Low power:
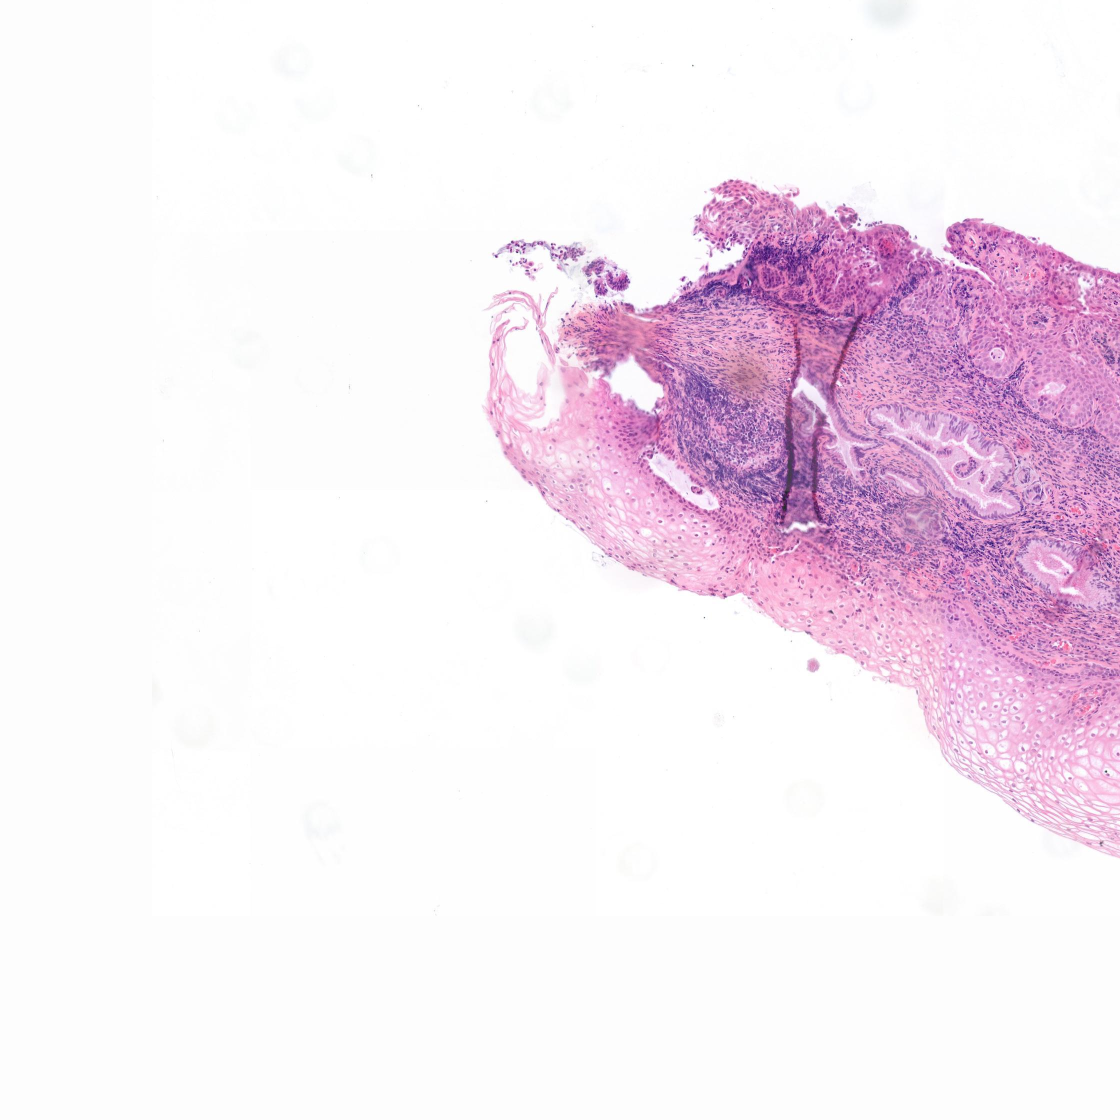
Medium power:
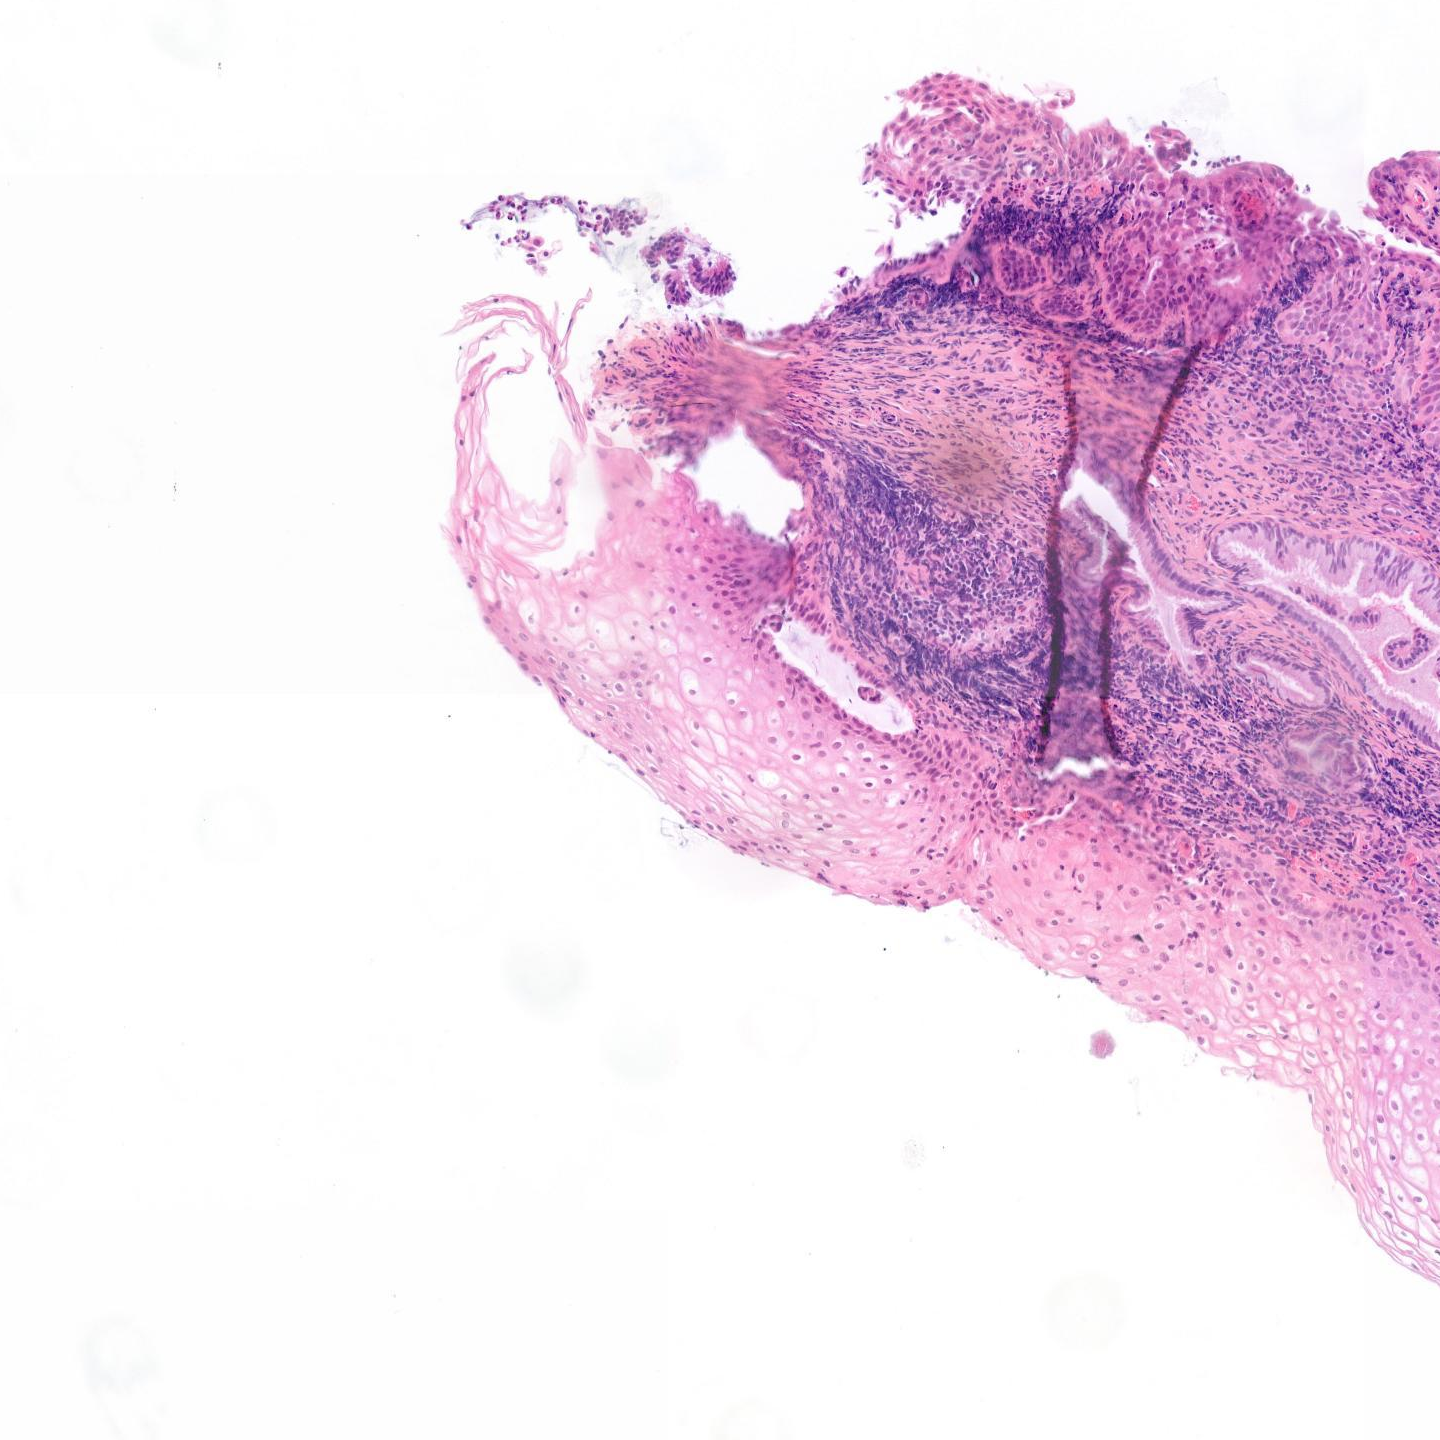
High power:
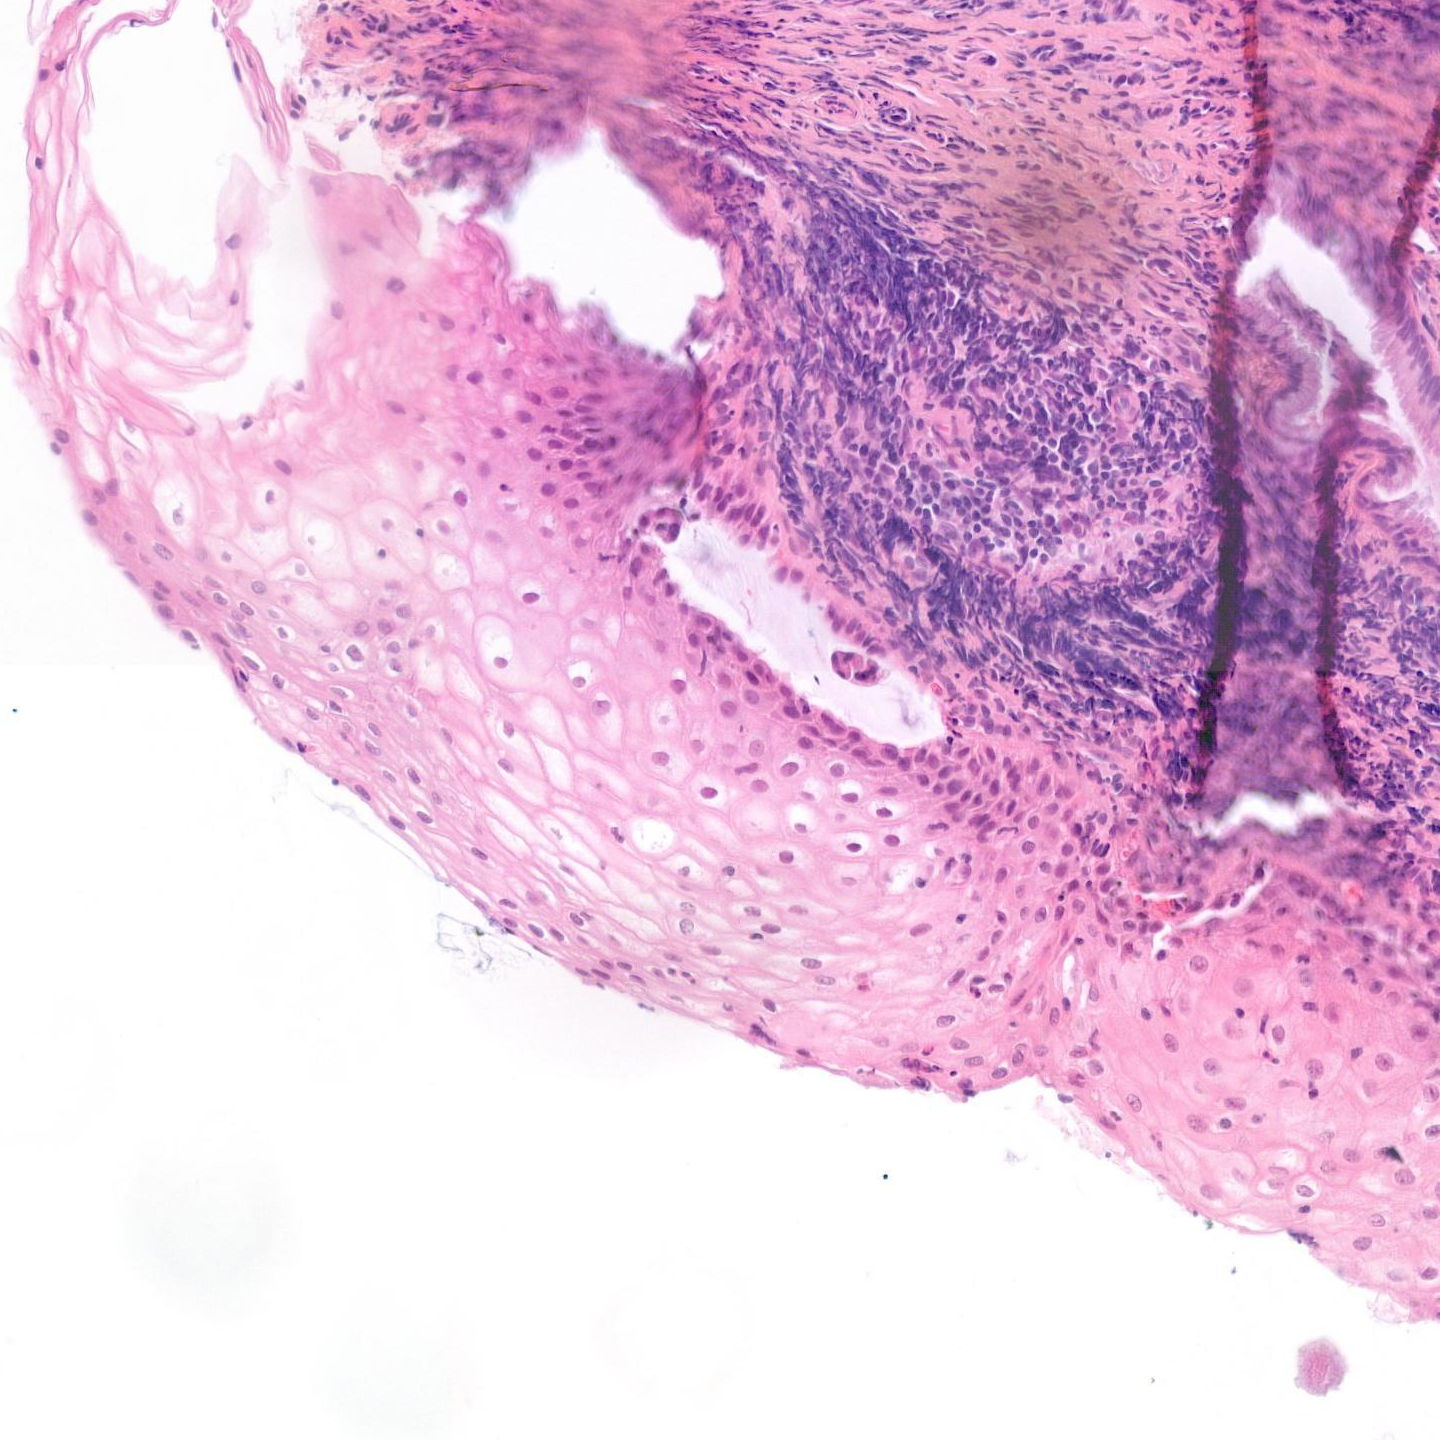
Cervical biopsy.
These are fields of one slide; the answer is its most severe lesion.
Slide grade: benign (normal or subnormal).